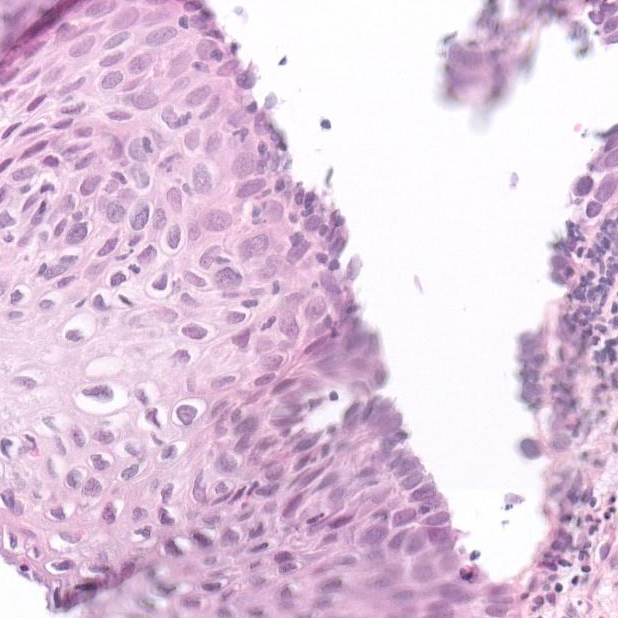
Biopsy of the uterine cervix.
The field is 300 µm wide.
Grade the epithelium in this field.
High-grade squamous intraepithelial lesion.